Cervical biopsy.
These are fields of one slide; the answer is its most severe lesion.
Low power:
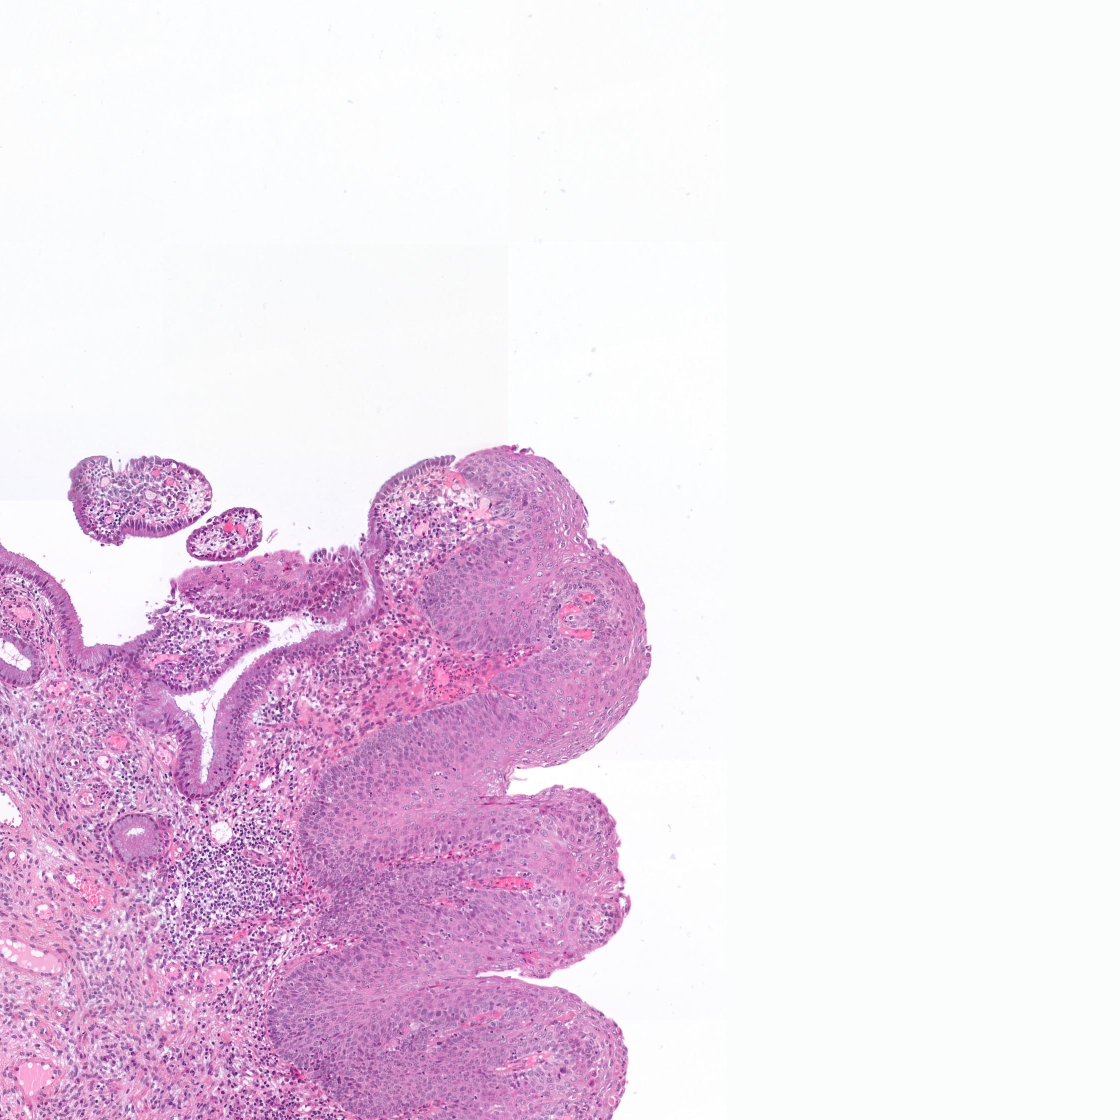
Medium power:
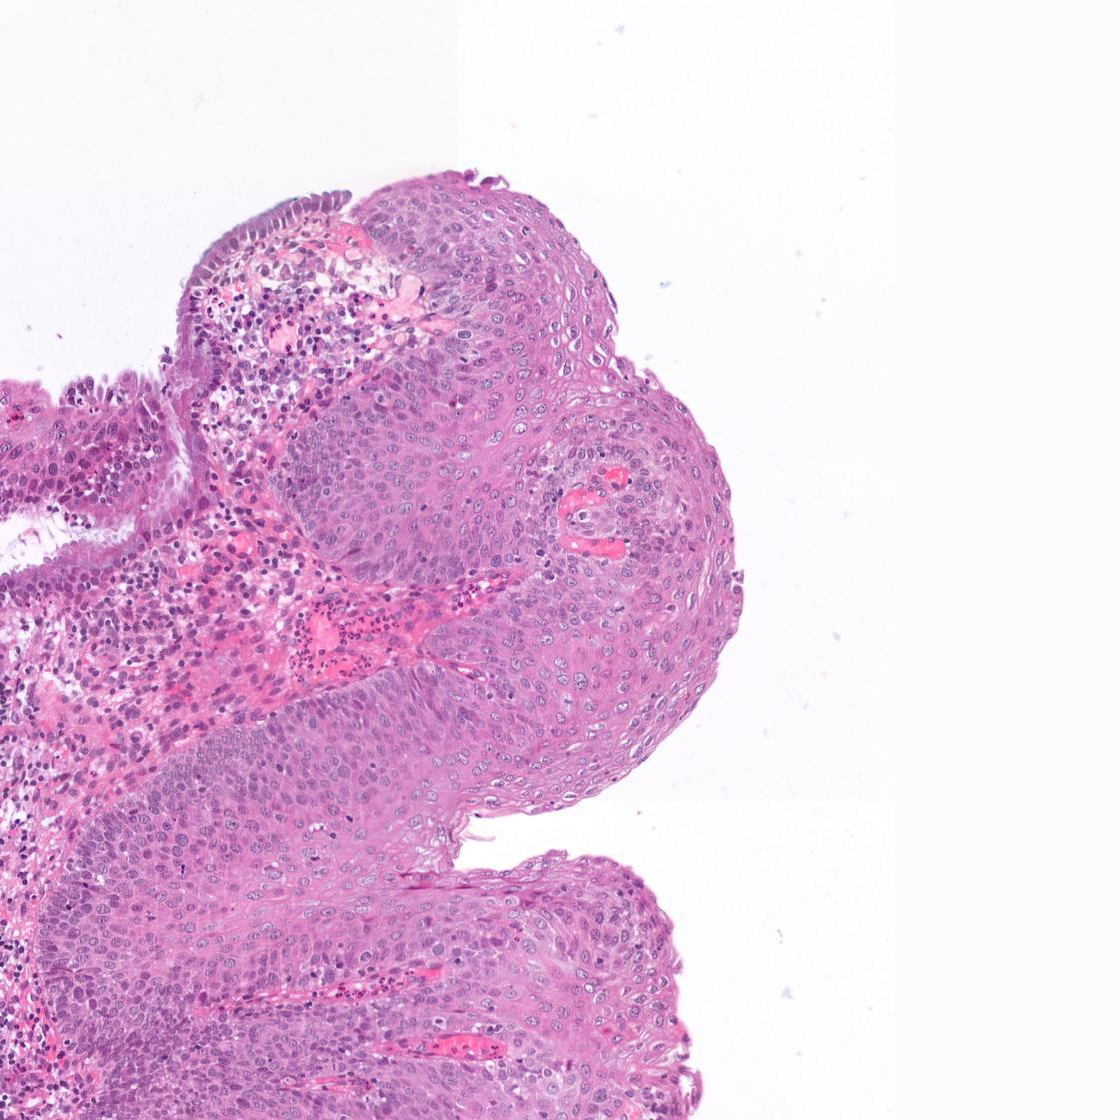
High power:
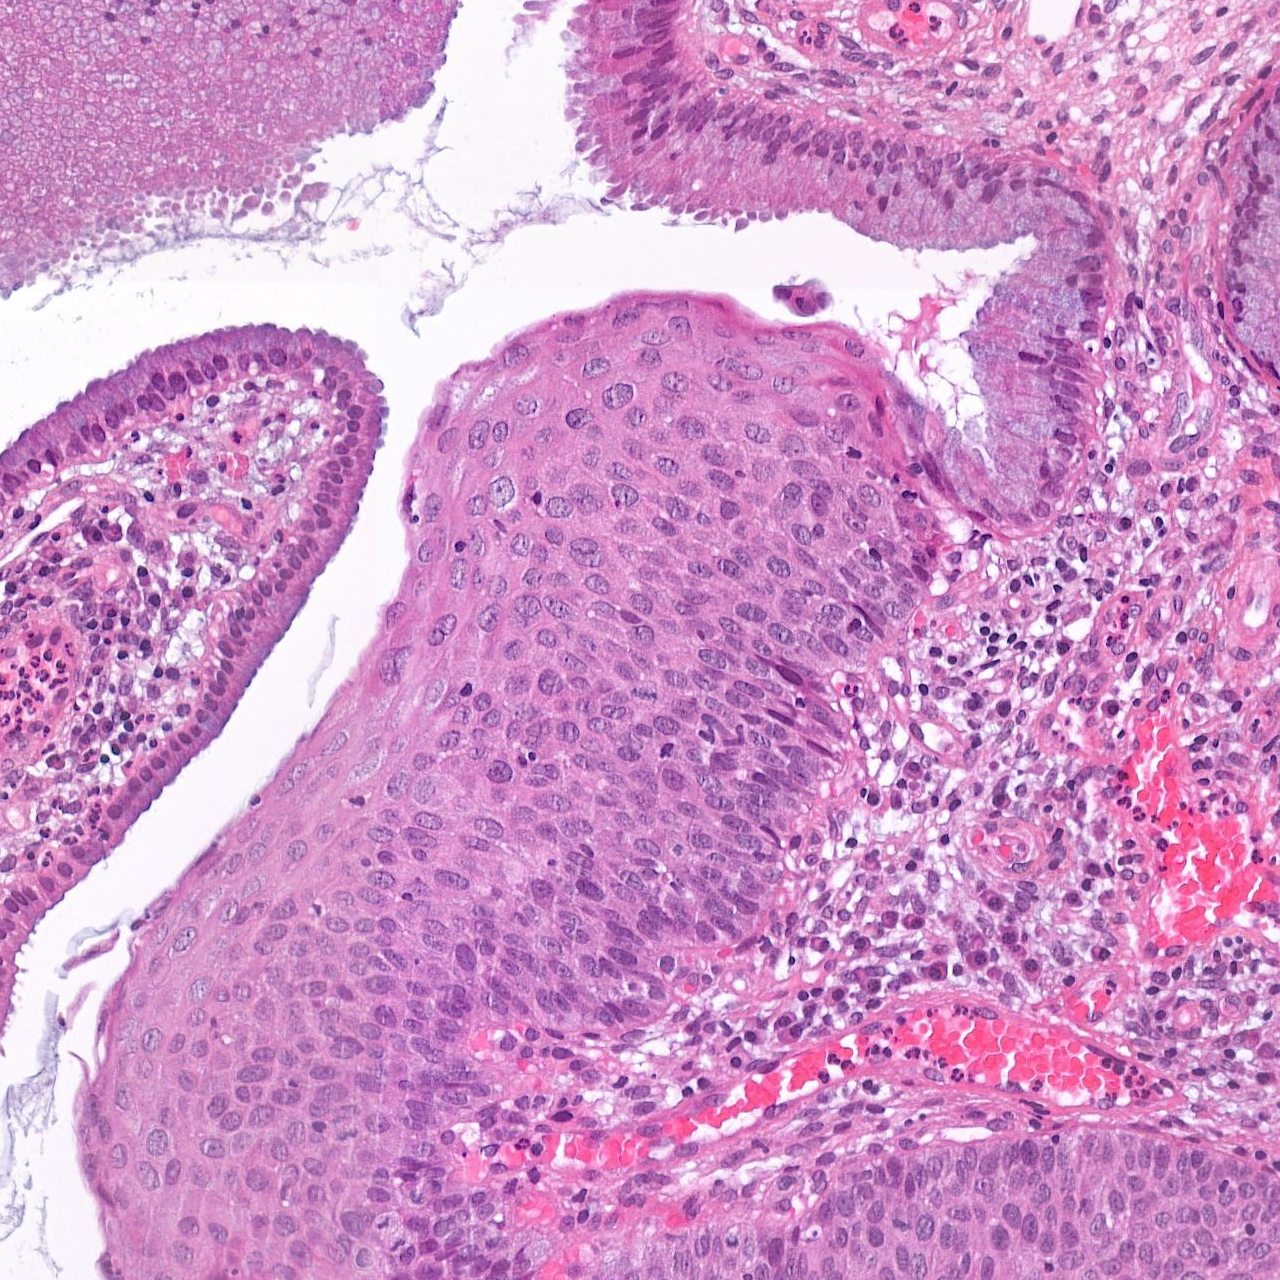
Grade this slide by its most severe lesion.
Slide grade: HSIL (high-grade squamous intraepithelial lesion).